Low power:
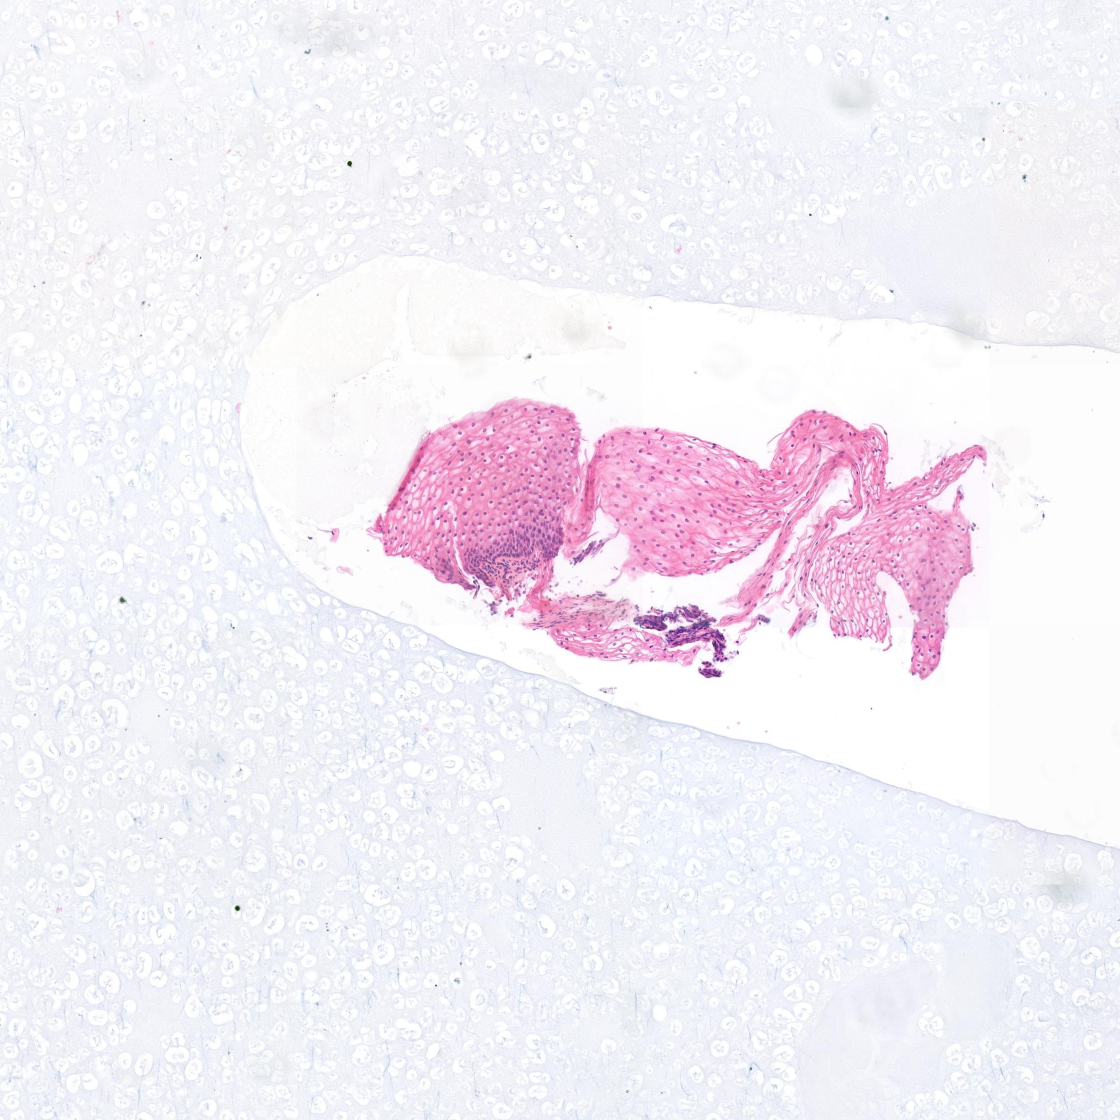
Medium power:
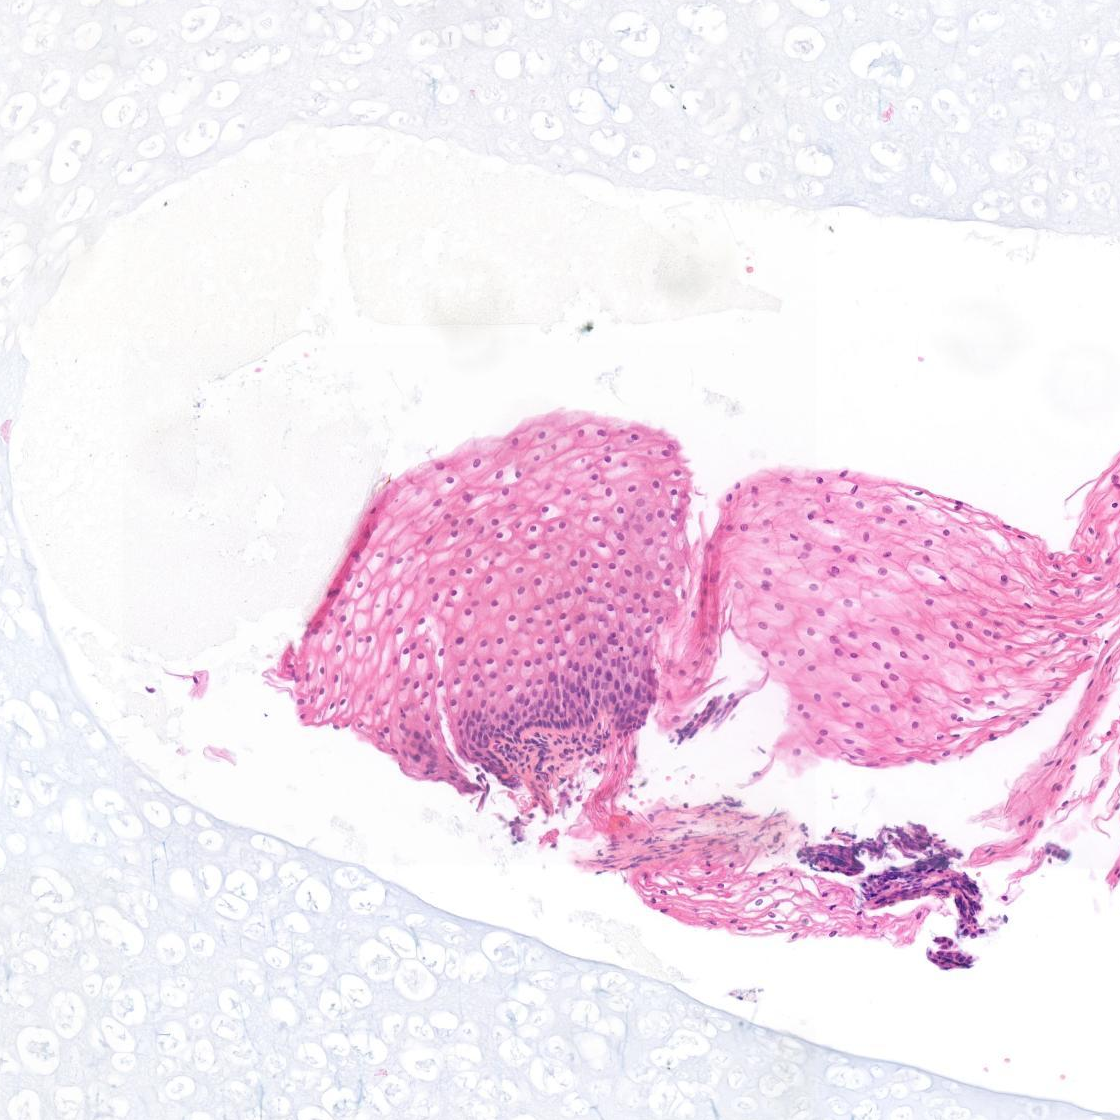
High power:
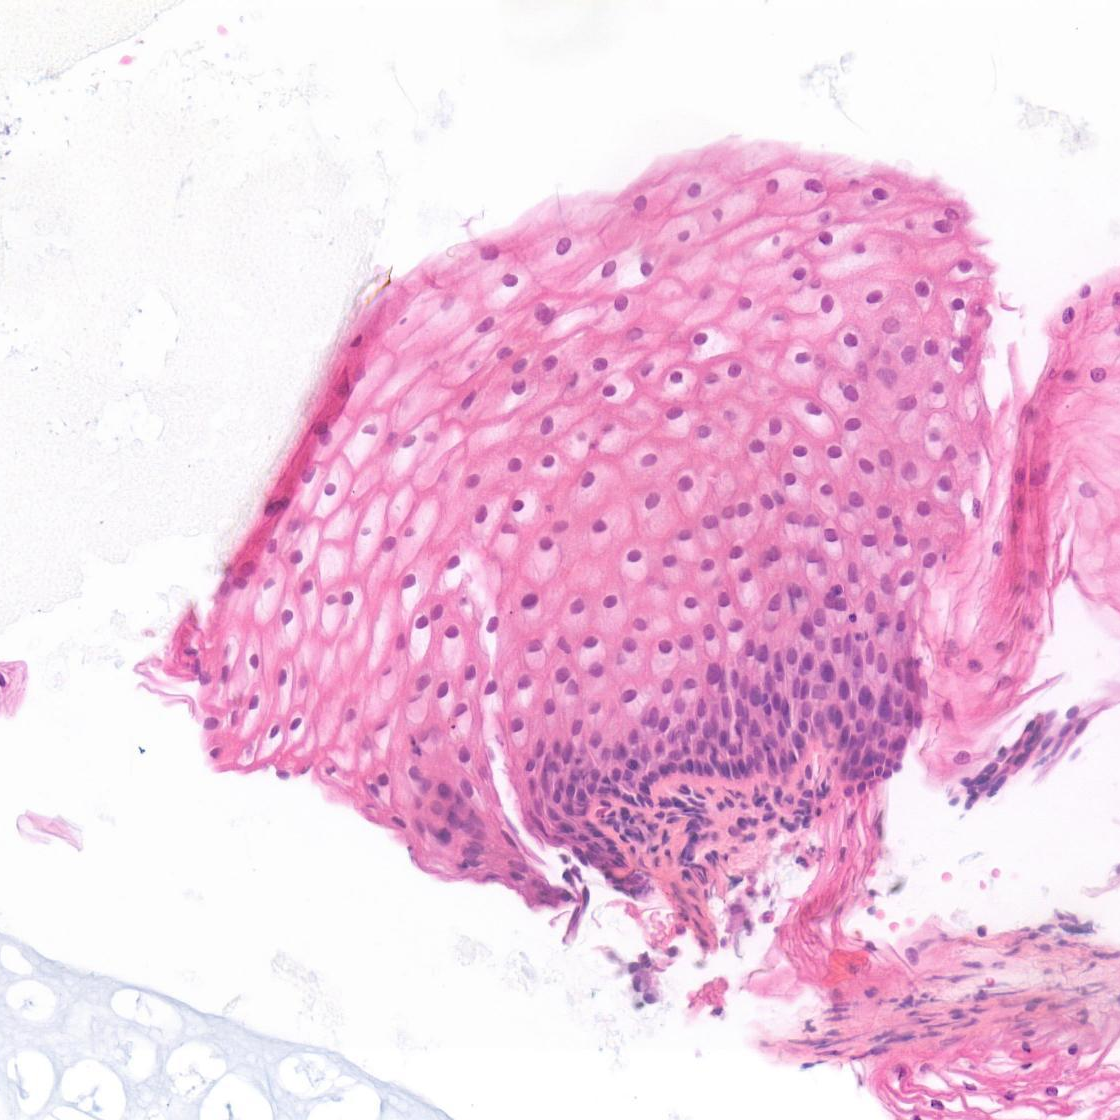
Biopsy of the uterine cervix.
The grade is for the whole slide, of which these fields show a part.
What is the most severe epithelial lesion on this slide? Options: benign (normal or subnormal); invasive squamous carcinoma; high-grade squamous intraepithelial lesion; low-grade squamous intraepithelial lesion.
Benign (normal or subnormal).